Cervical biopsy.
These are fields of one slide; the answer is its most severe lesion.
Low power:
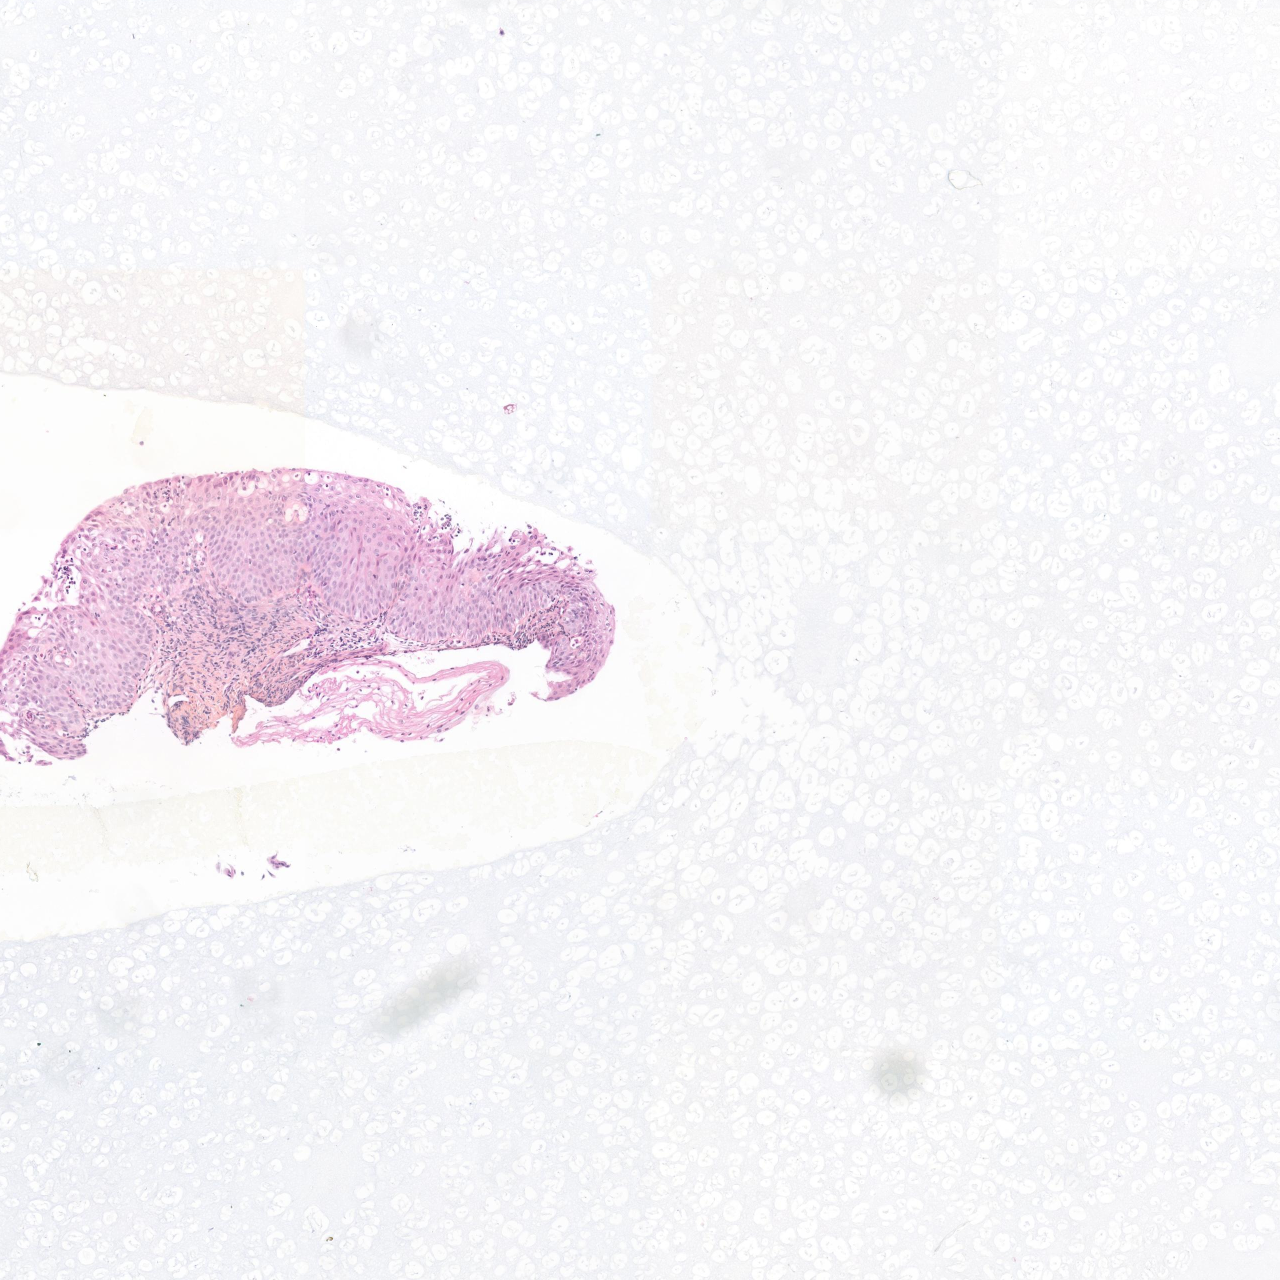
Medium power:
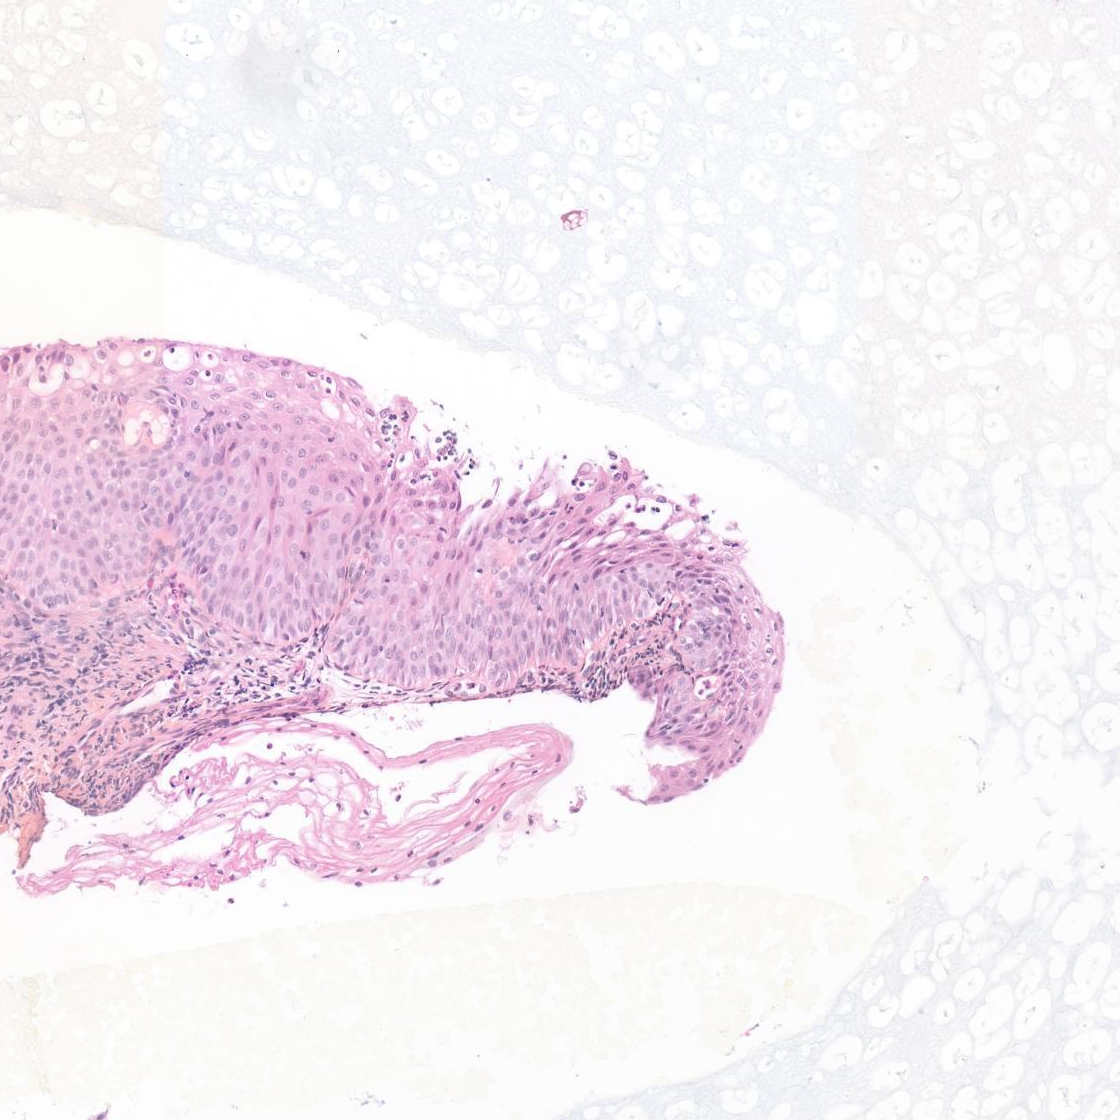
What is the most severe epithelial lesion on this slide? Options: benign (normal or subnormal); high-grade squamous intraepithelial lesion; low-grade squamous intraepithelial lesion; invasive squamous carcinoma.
Low-grade squamous intraepithelial lesion.